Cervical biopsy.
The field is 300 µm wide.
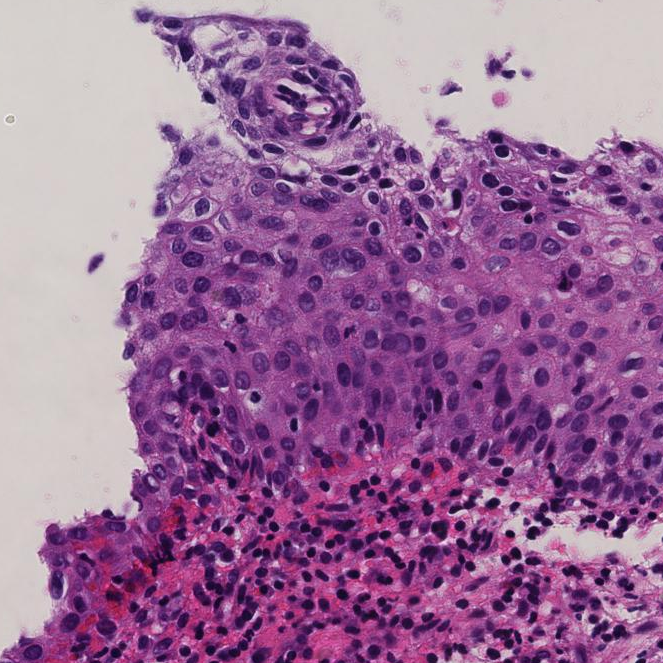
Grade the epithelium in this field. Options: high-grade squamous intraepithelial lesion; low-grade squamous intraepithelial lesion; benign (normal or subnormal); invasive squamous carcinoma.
High-grade squamous intraepithelial lesion.